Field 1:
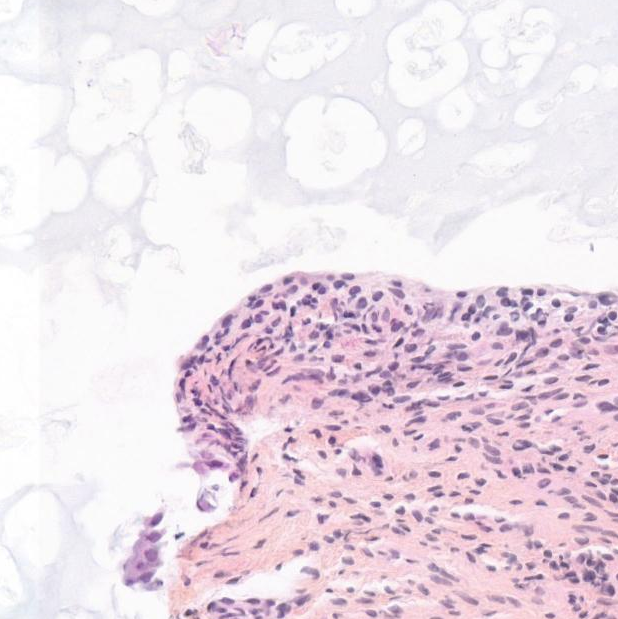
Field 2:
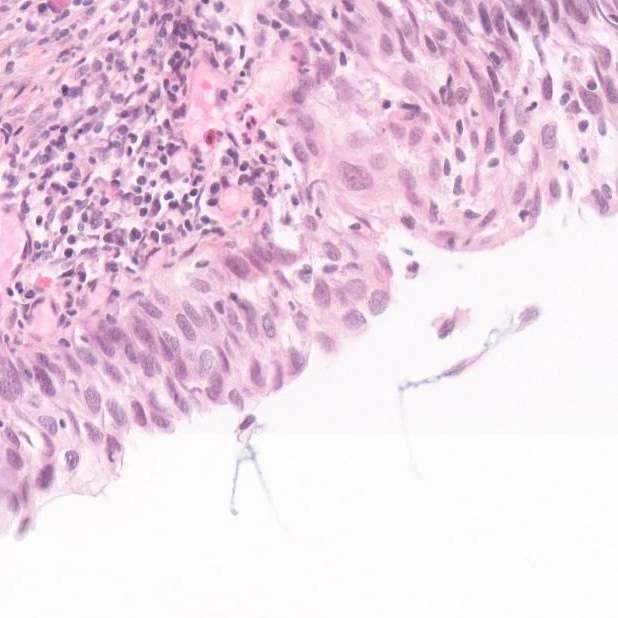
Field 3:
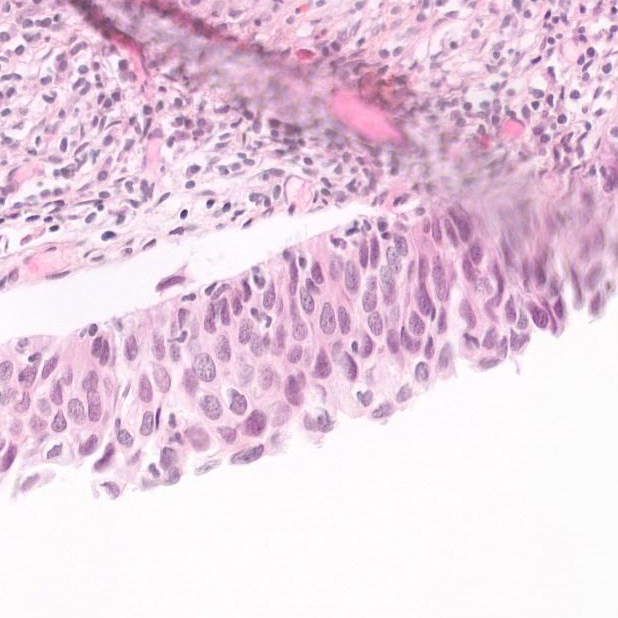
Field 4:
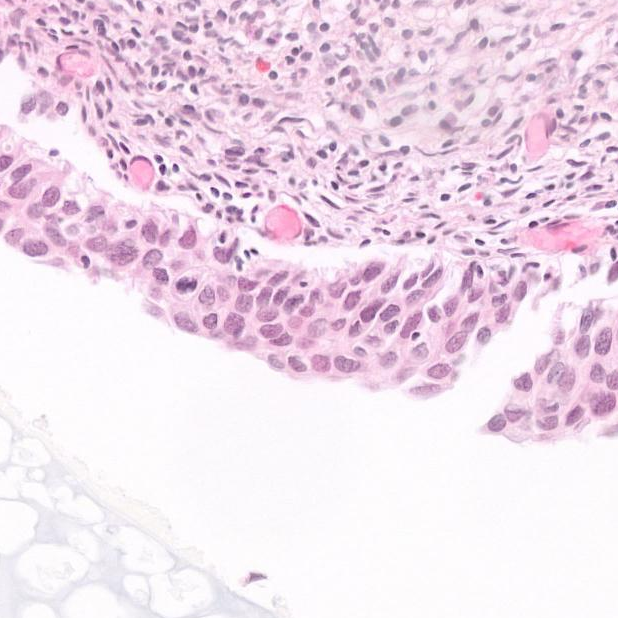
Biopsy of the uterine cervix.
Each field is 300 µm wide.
Field 1: HSIL (high-grade squamous intraepithelial lesion).
Field 2: HSIL (high-grade squamous intraepithelial lesion).
Field 3: HSIL (high-grade squamous intraepithelial lesion).
Field 4: HSIL (high-grade squamous intraepithelial lesion).